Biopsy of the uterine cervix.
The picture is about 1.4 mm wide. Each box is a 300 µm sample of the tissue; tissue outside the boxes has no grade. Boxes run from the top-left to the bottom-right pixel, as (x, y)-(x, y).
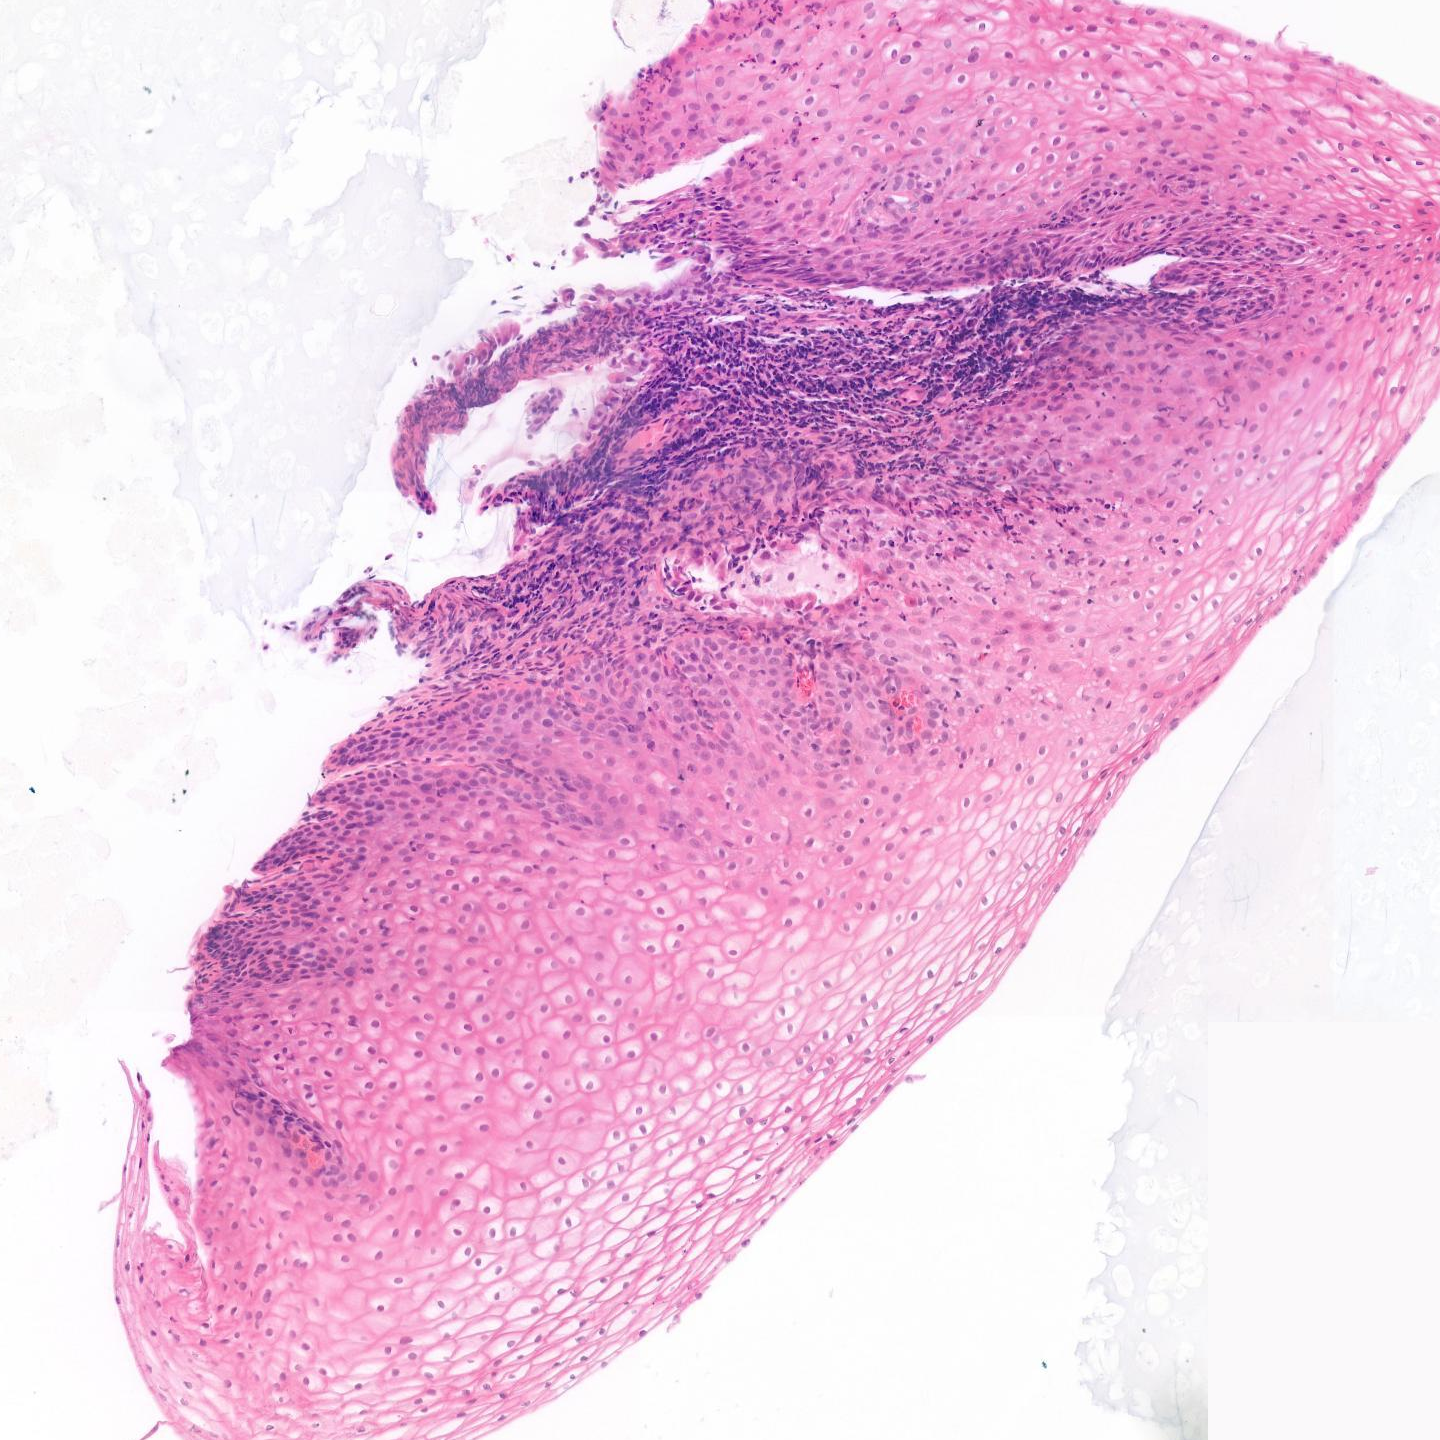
Benign (normal or subnormal): (829, 0)-(1139, 223); (1005, 186)-(1315, 495); (677, 578)-(987, 887); (489, 810)-(799, 1119); (129, 1074)-(439, 1383)